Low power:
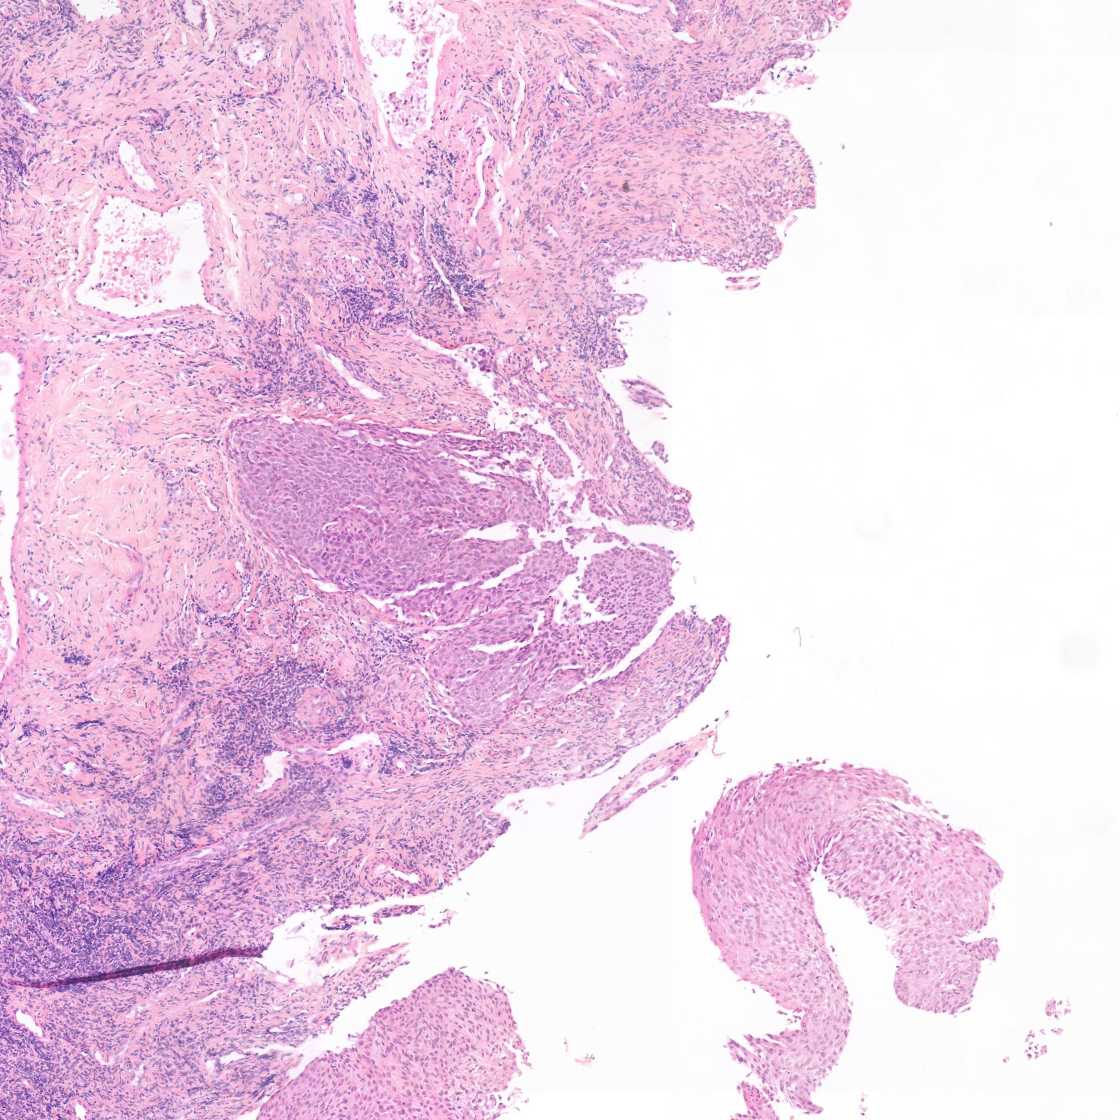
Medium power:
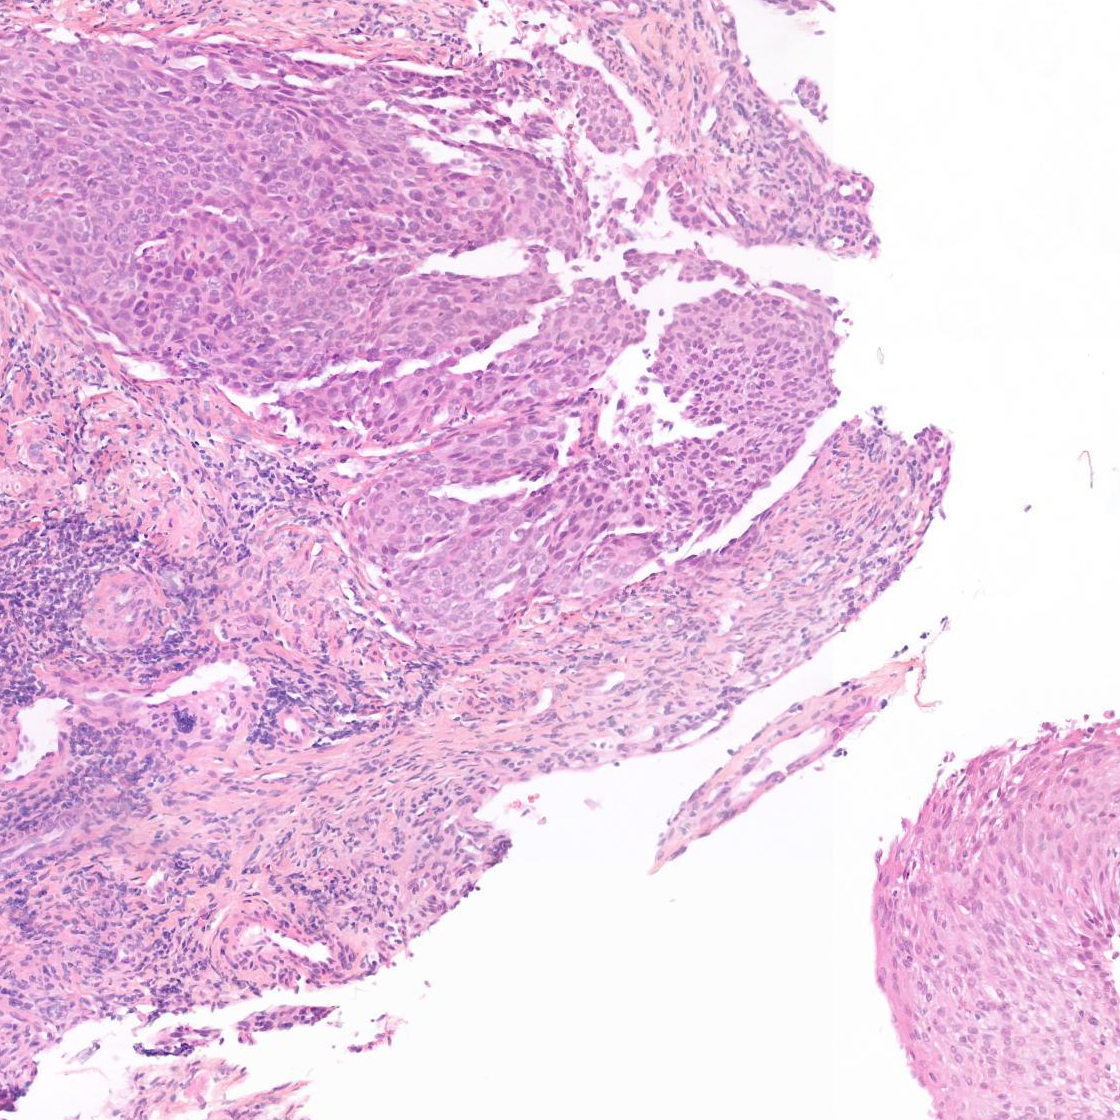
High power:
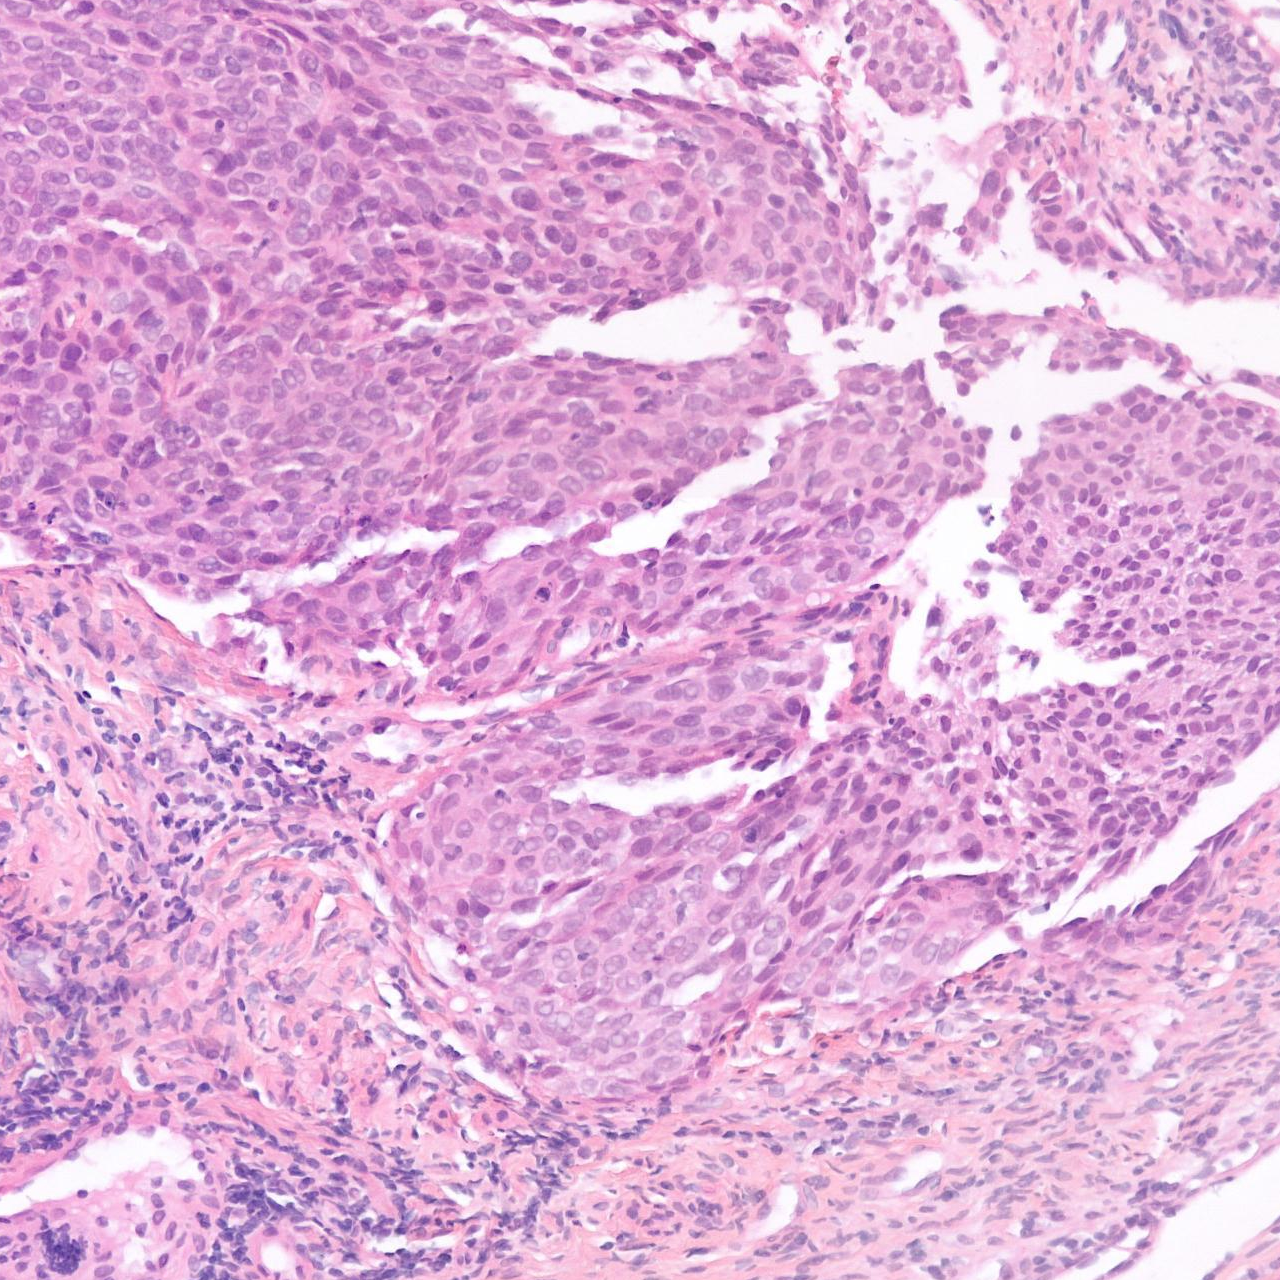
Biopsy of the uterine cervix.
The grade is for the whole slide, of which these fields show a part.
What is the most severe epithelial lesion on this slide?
Invasive cancer (squamous carcinoma).